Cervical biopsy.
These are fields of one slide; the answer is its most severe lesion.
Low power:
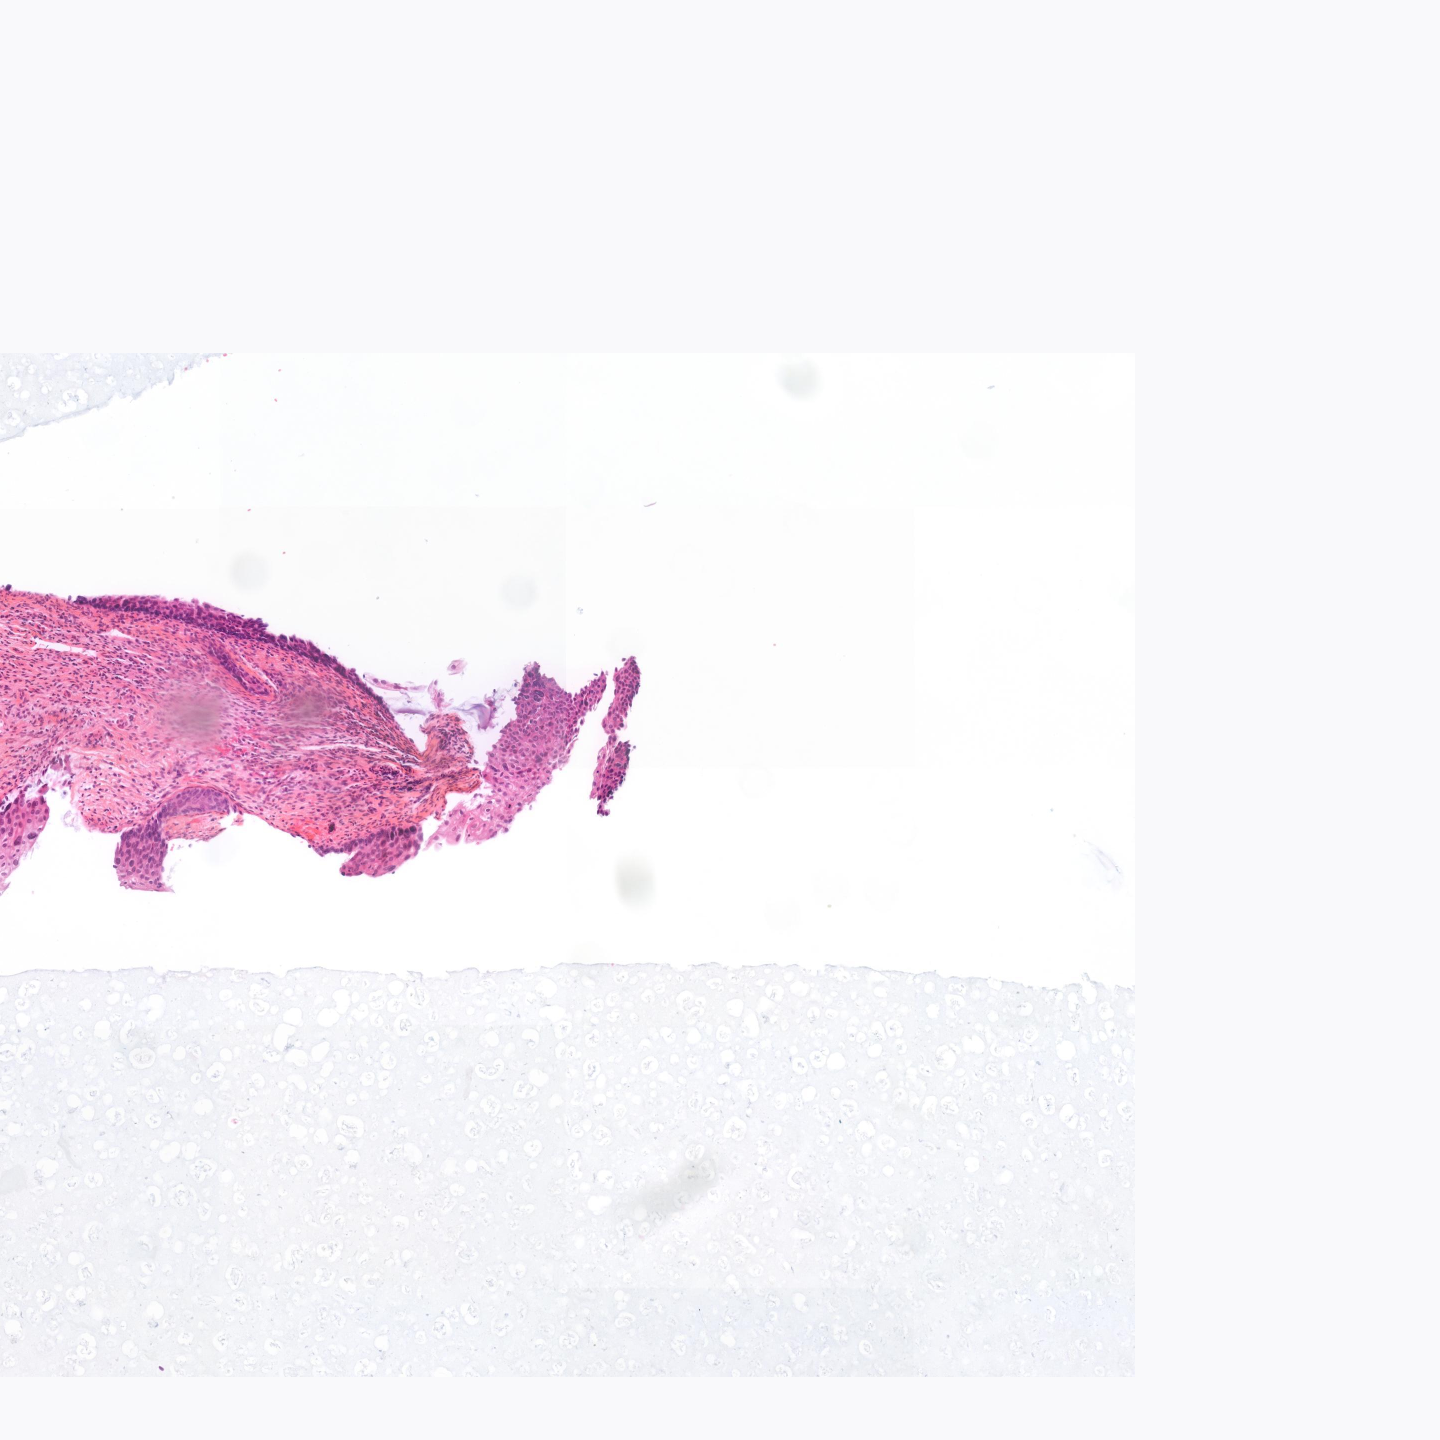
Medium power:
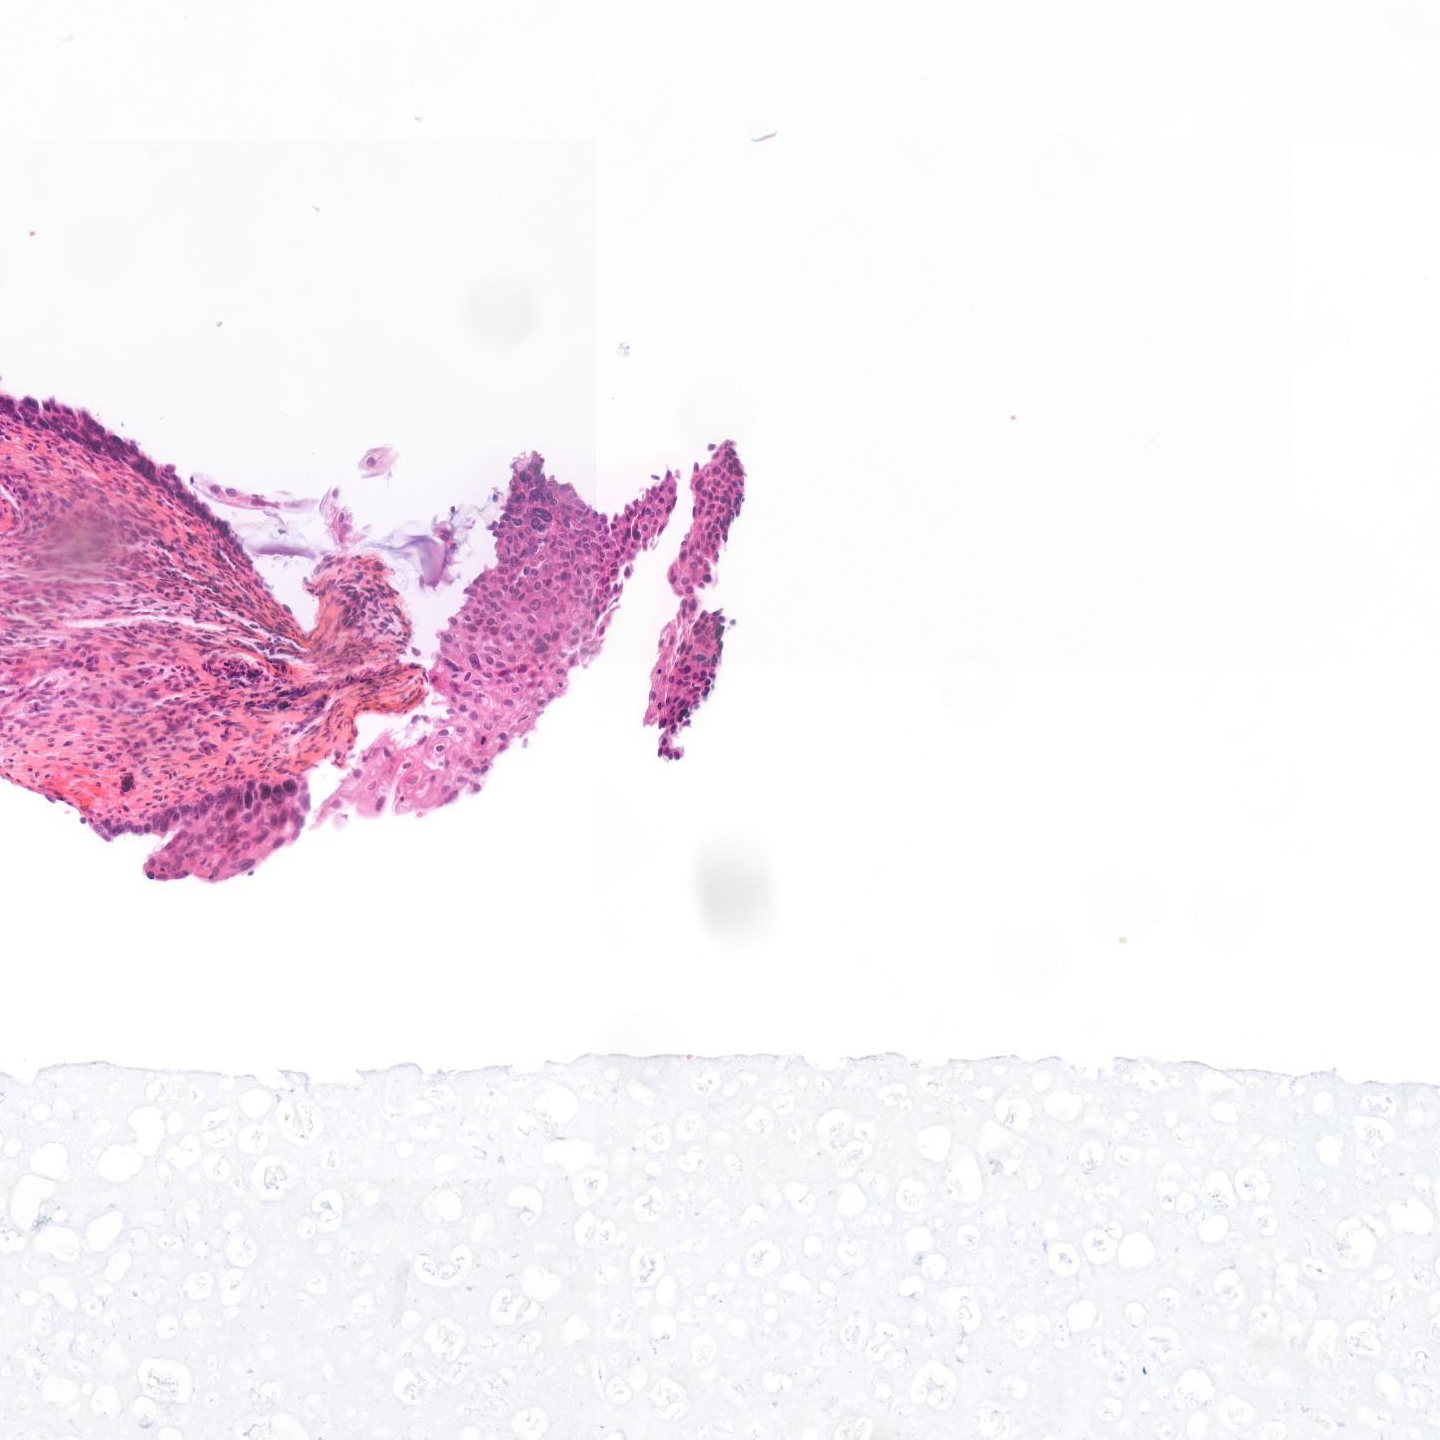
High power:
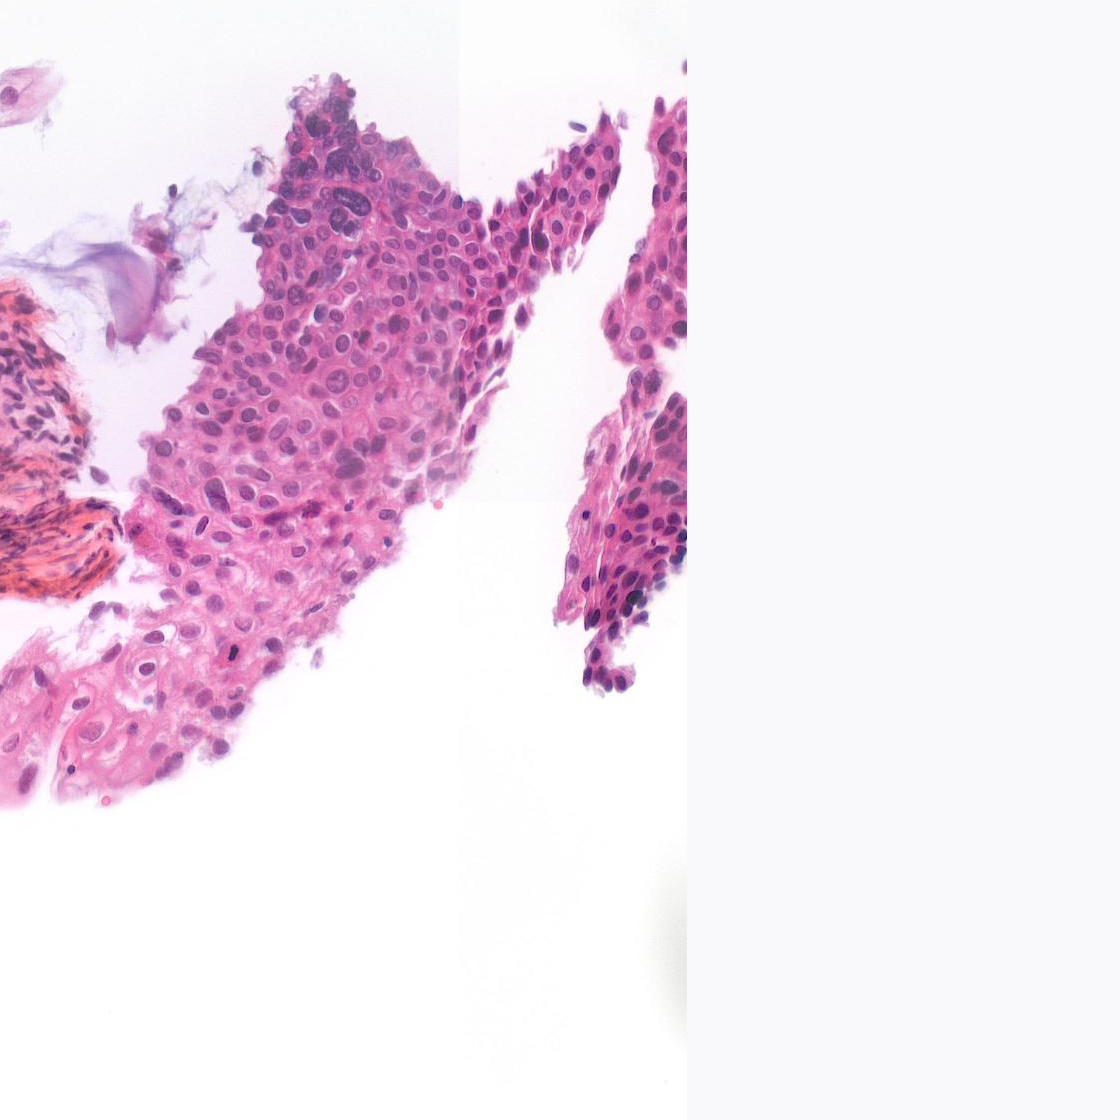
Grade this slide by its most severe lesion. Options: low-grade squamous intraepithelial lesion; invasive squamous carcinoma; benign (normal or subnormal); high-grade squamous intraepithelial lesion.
High-grade squamous intraepithelial lesion.